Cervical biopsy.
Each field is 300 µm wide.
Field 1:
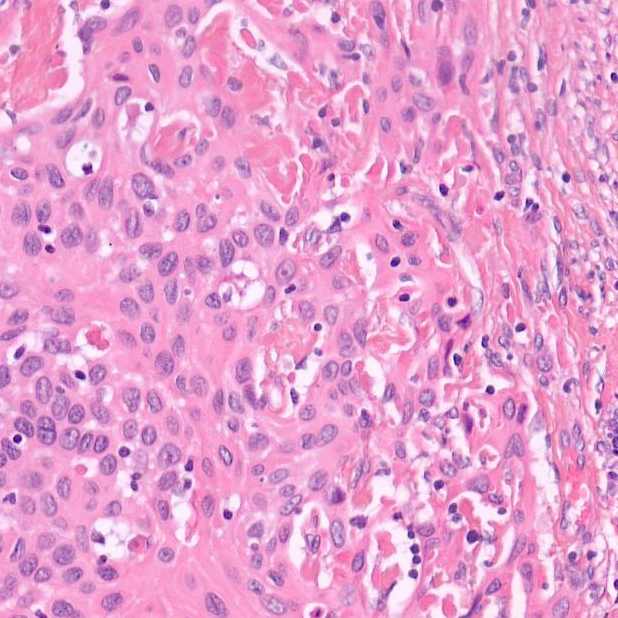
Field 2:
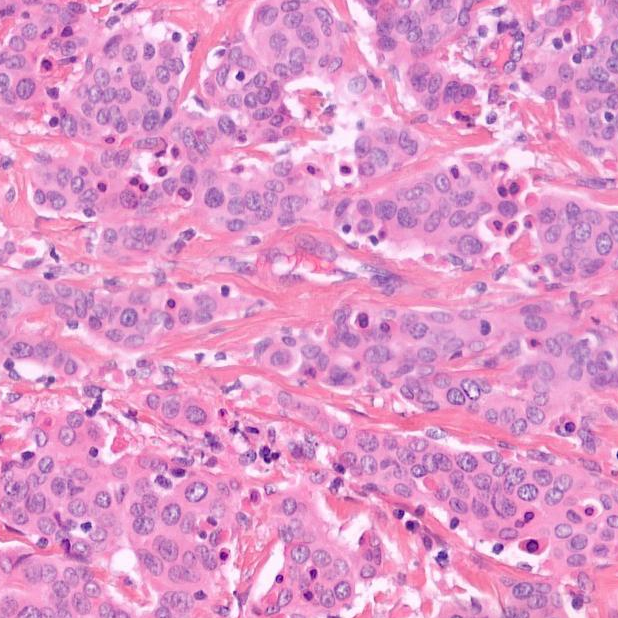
Field 1: invasive squamous carcinoma.
Field 2: invasive squamous carcinoma.